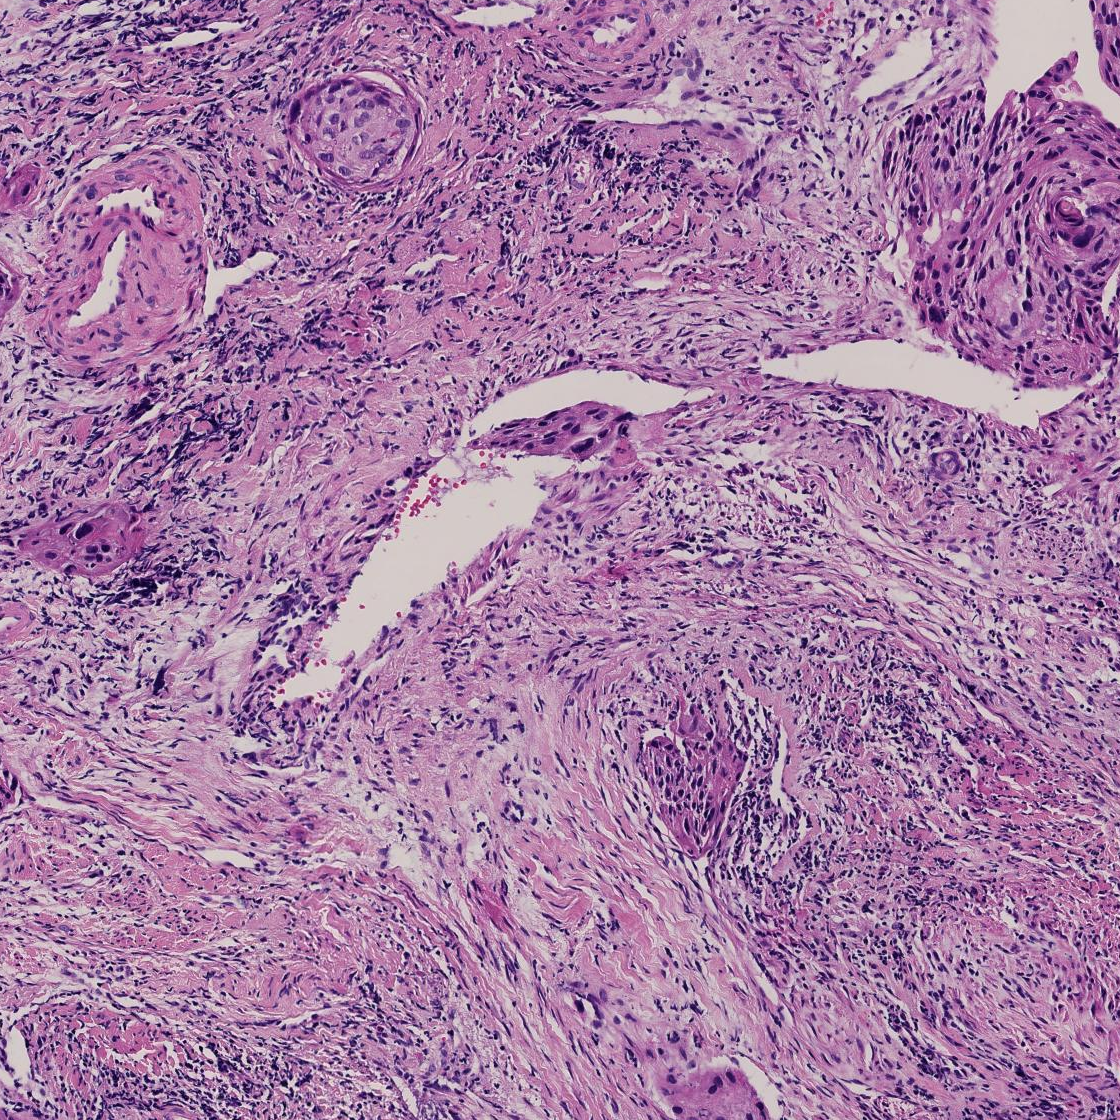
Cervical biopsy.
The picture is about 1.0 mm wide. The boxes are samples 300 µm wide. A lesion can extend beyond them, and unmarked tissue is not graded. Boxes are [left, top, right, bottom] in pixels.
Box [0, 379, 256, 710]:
Invasive cancer (squamous carcinoma).
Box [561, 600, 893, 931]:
Invasive cancer (squamous carcinoma).